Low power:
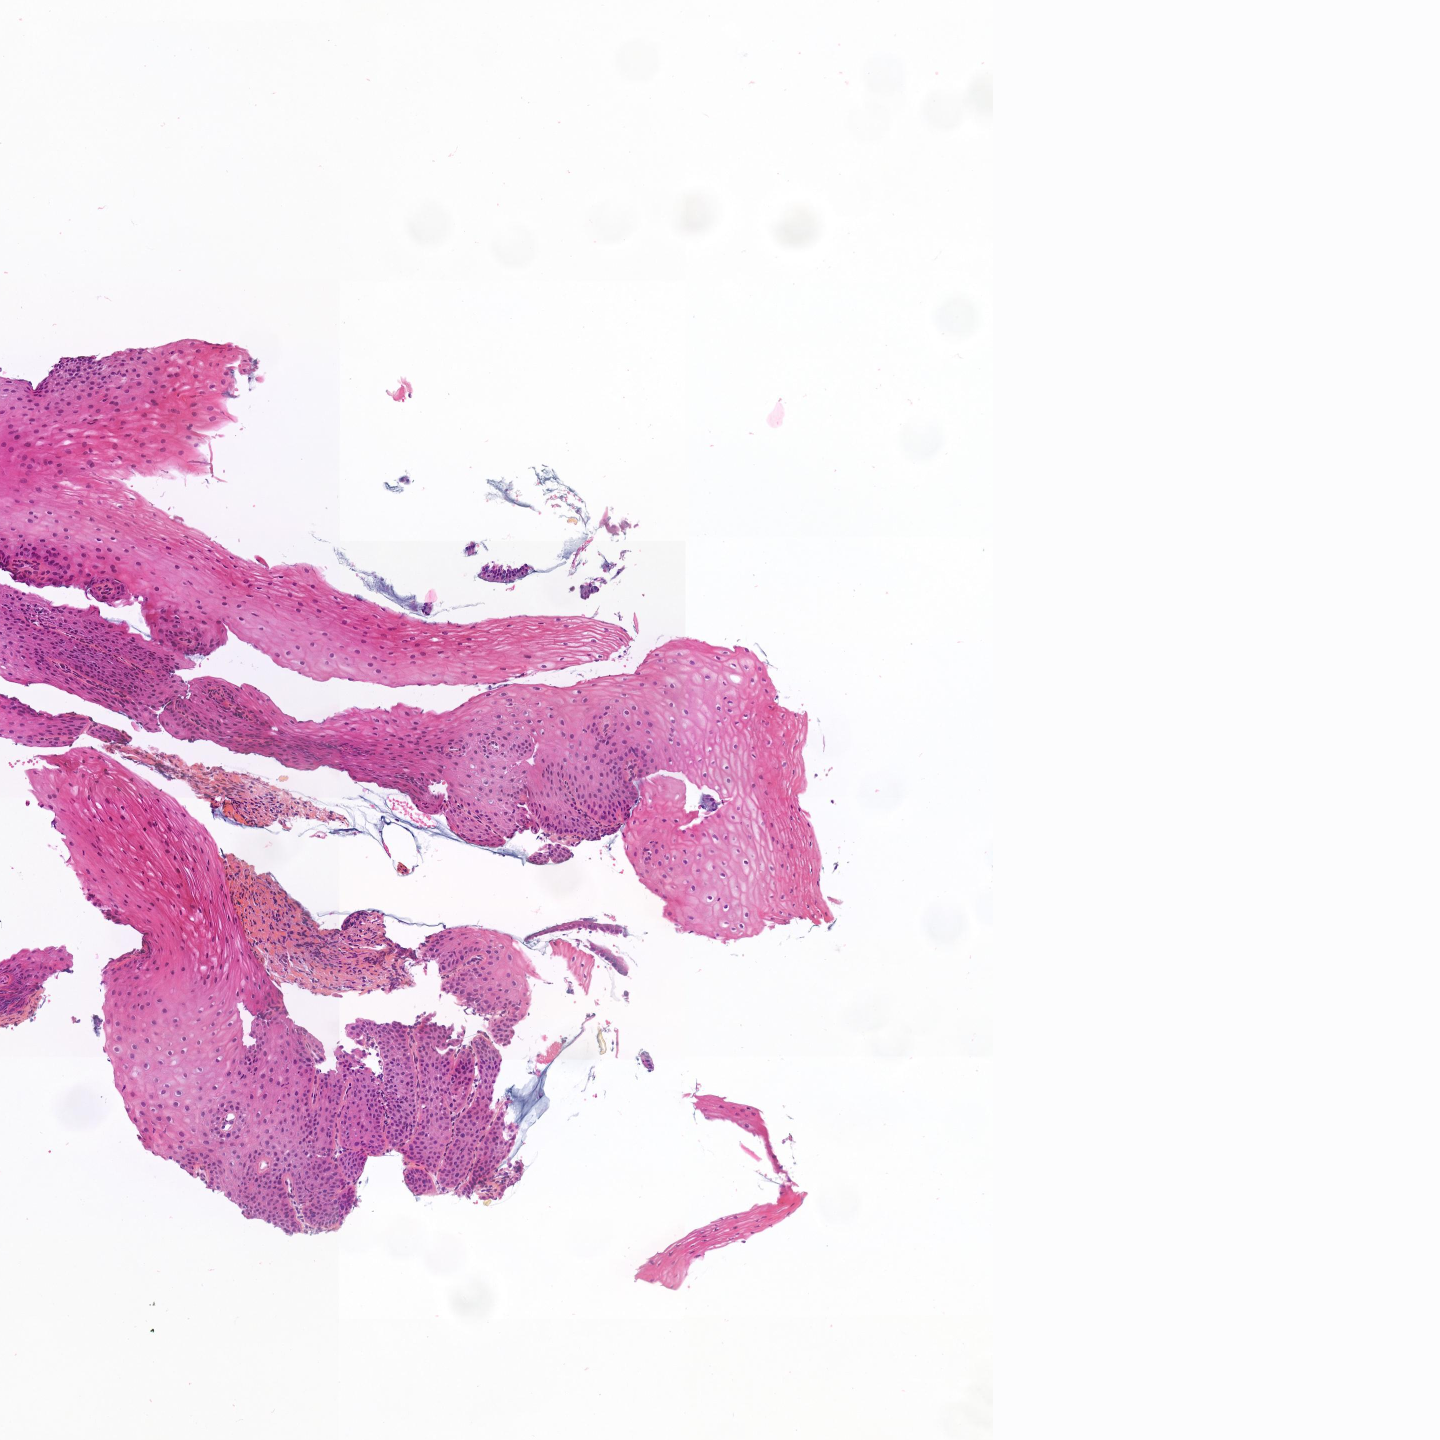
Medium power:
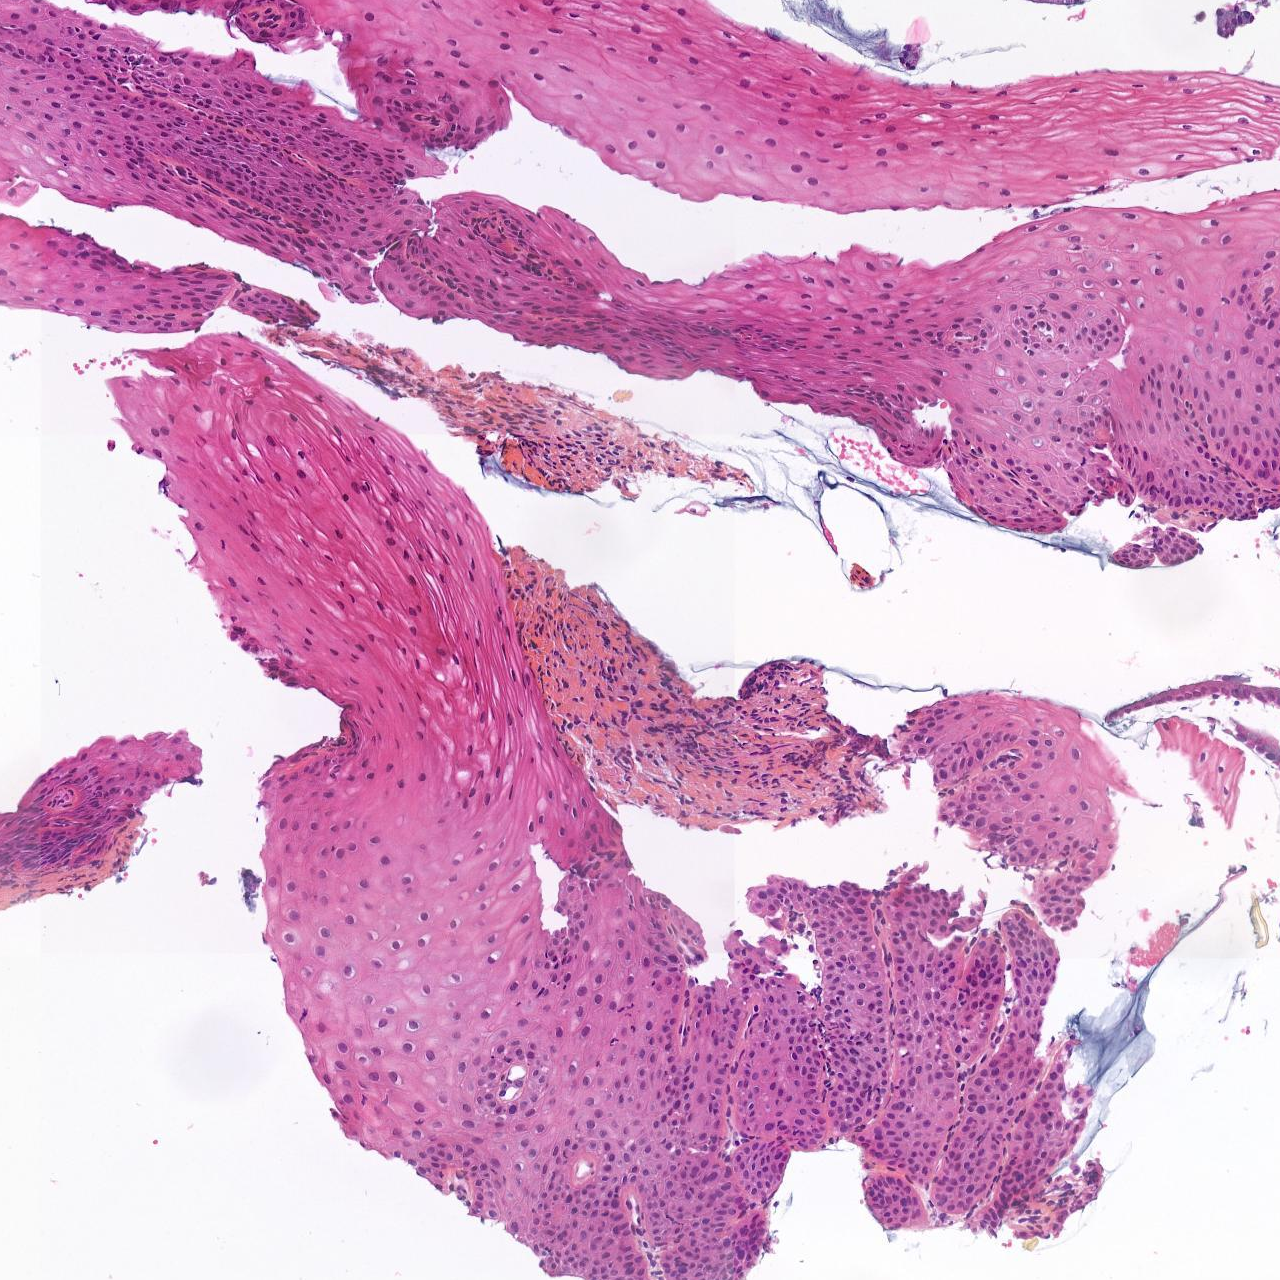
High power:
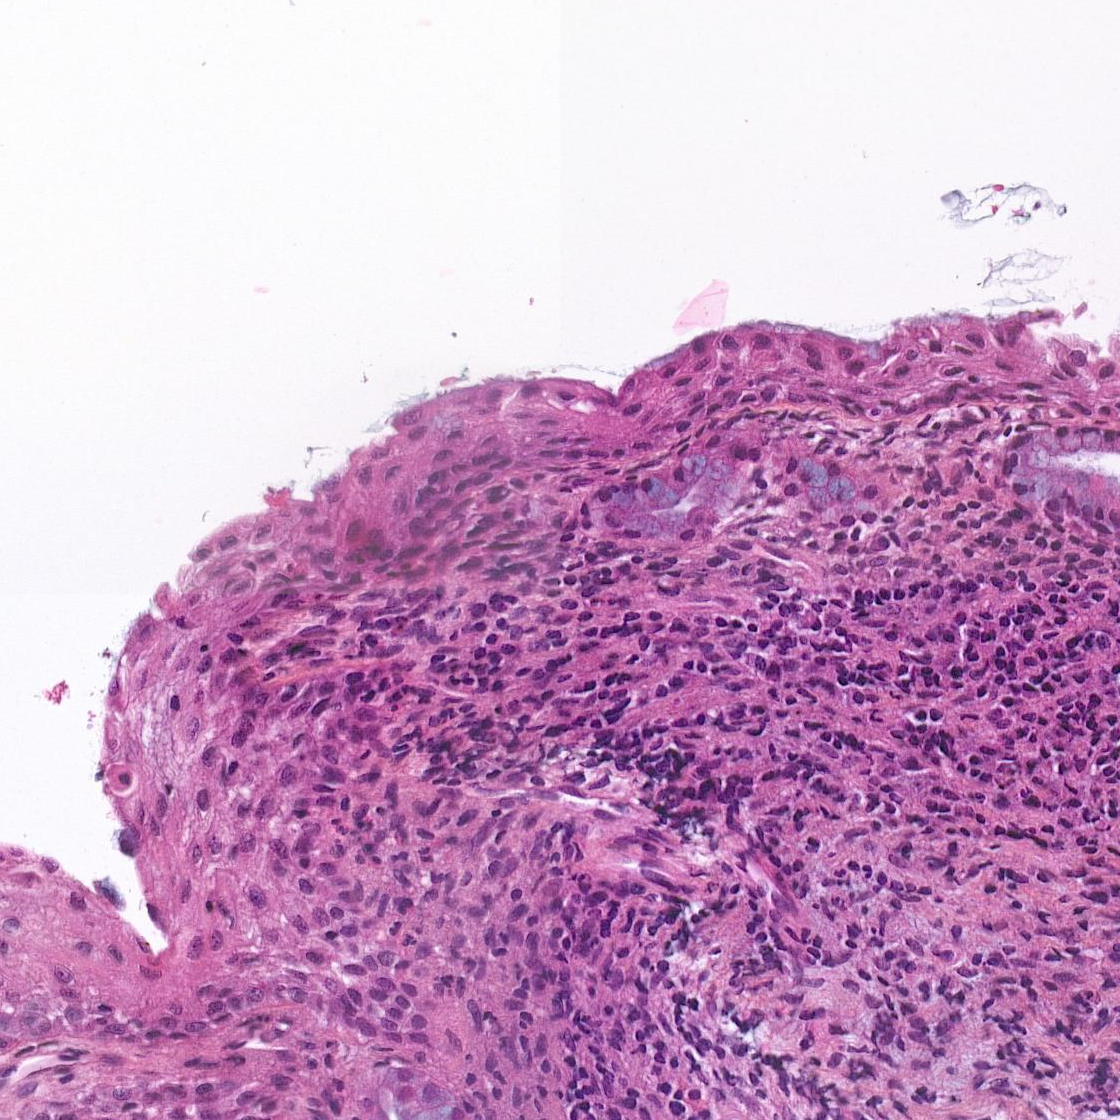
Cervical biopsy.
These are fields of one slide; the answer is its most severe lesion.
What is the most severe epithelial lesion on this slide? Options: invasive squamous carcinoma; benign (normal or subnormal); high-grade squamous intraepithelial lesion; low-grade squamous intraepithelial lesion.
Benign (normal or subnormal).